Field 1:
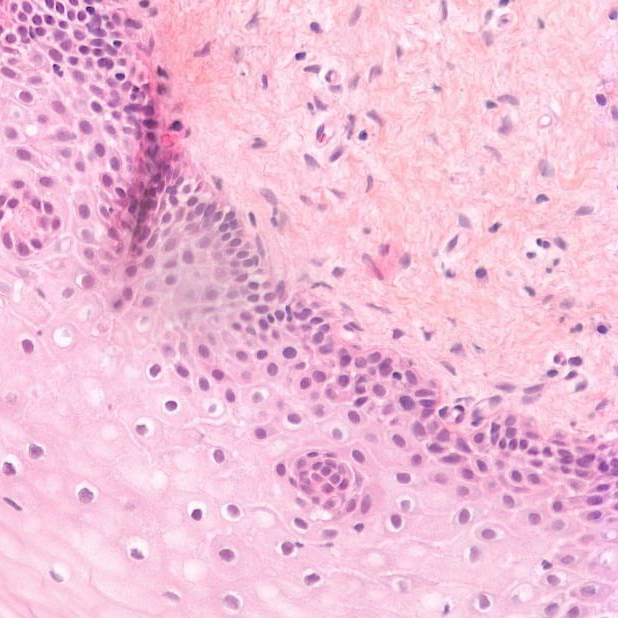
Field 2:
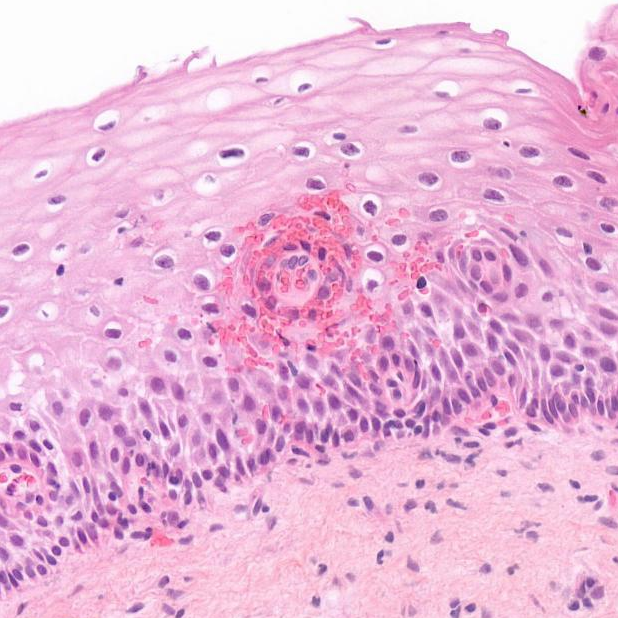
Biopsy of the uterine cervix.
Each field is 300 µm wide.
Field 1: benign.
Field 2: benign.